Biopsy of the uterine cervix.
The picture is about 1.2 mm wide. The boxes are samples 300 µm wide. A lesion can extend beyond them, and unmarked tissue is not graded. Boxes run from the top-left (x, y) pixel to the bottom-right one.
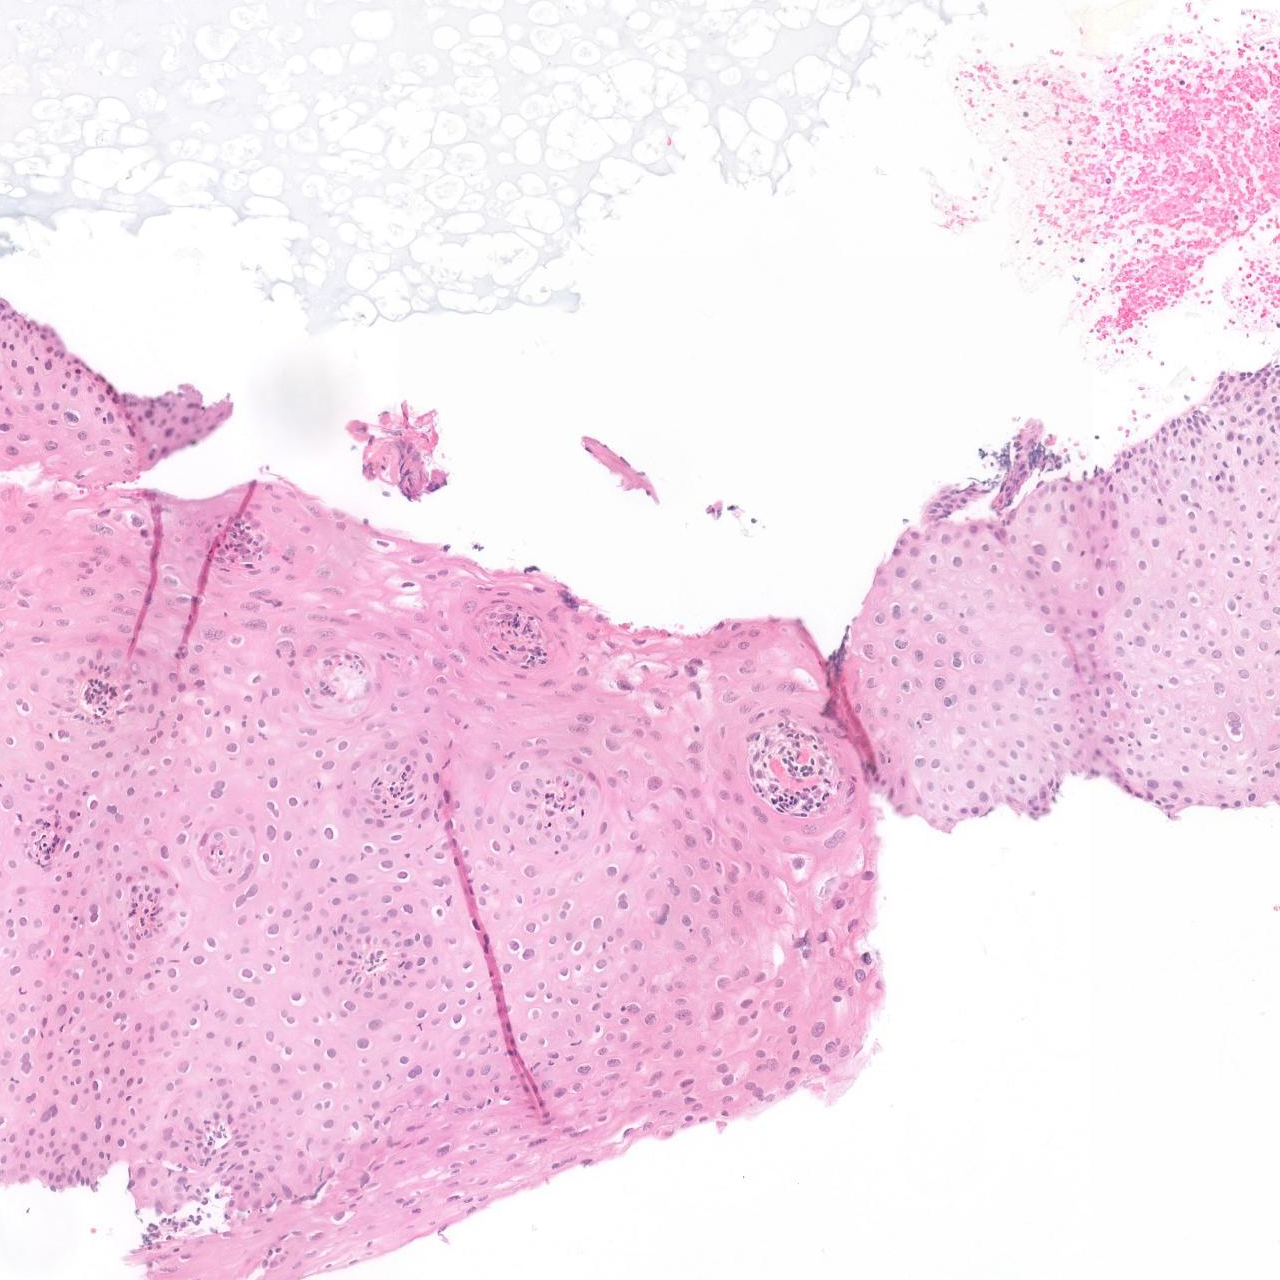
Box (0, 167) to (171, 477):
LSIL (low-grade squamous intraepithelial lesion).
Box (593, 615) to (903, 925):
LSIL (low-grade squamous intraepithelial lesion).